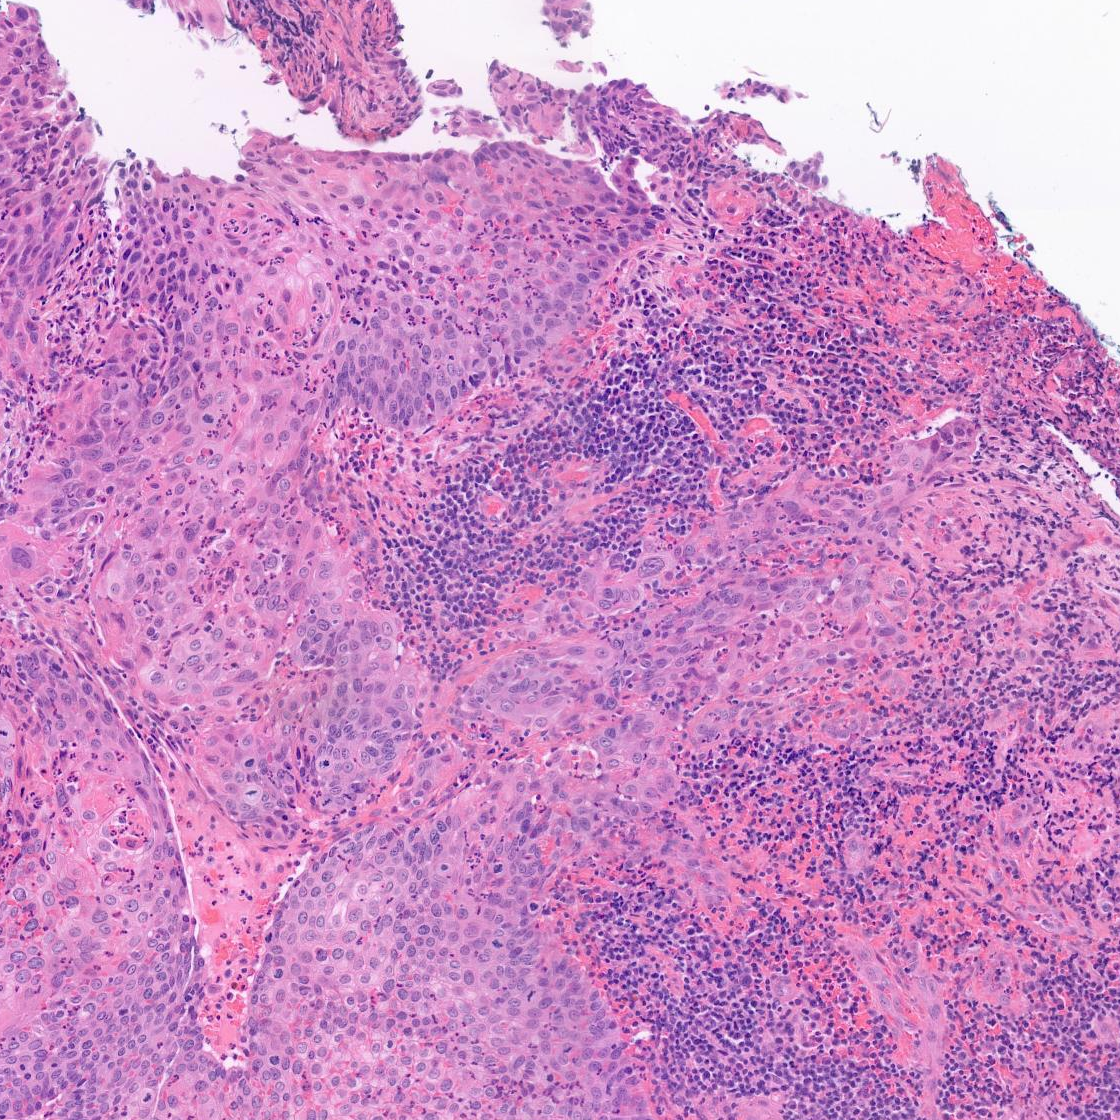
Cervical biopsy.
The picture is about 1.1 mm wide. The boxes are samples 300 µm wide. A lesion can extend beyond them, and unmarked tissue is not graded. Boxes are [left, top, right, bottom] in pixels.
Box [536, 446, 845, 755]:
Invasive squamous carcinoma.
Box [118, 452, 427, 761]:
Invasive squamous carcinoma.